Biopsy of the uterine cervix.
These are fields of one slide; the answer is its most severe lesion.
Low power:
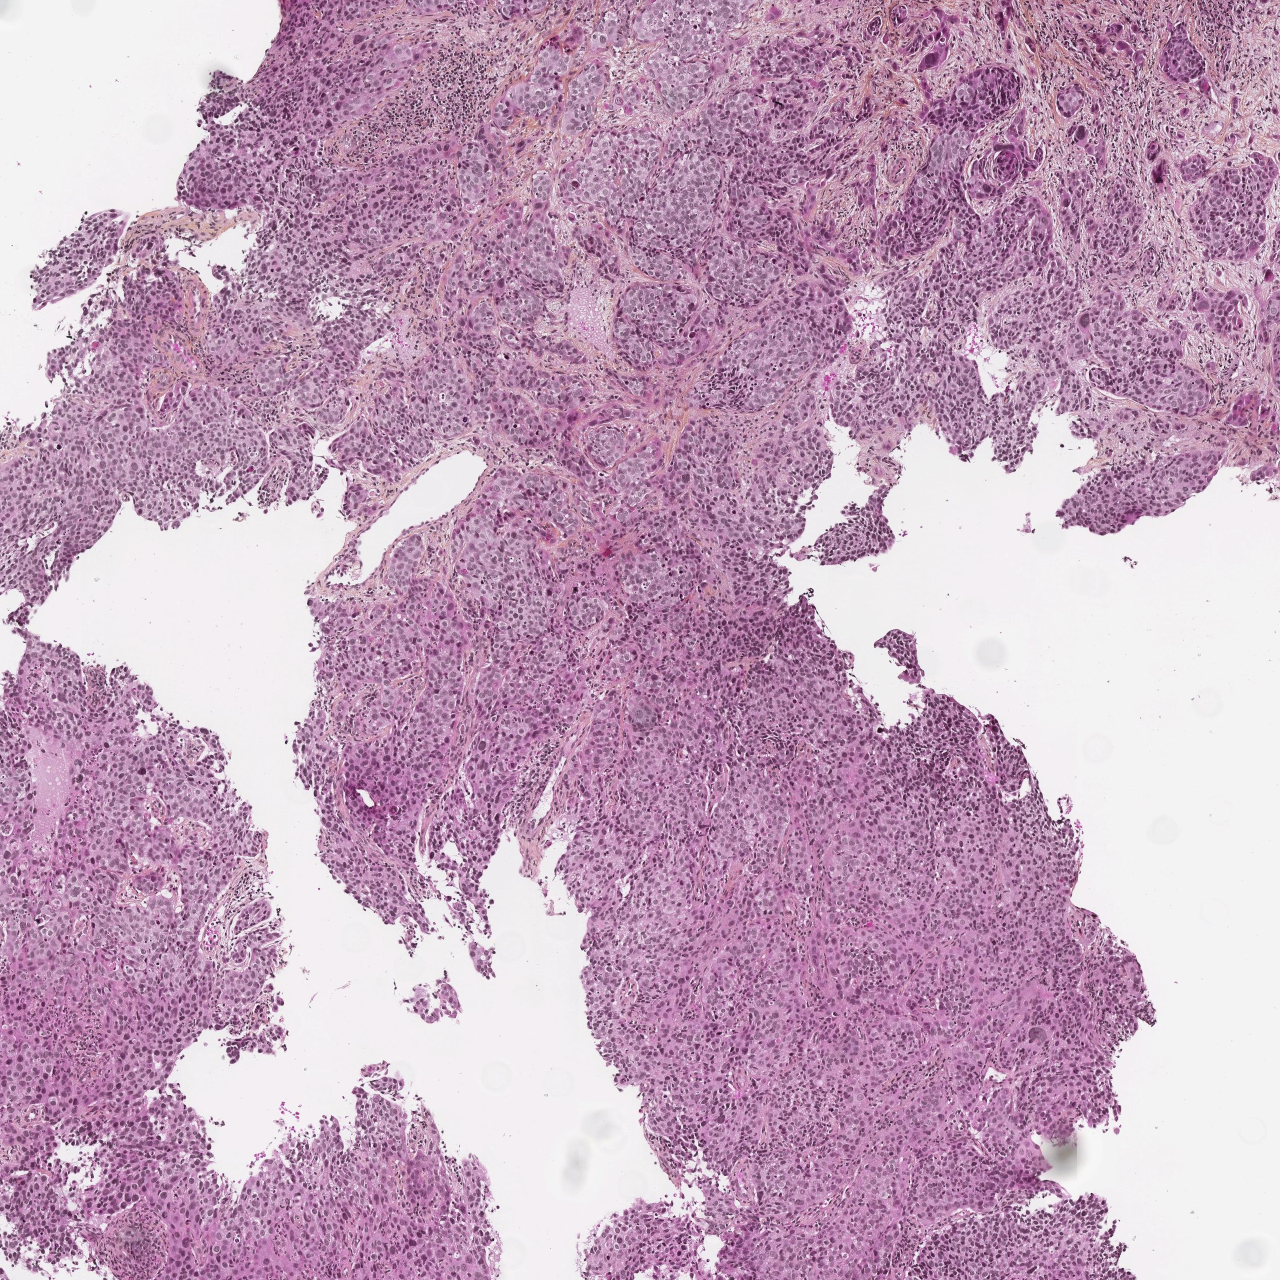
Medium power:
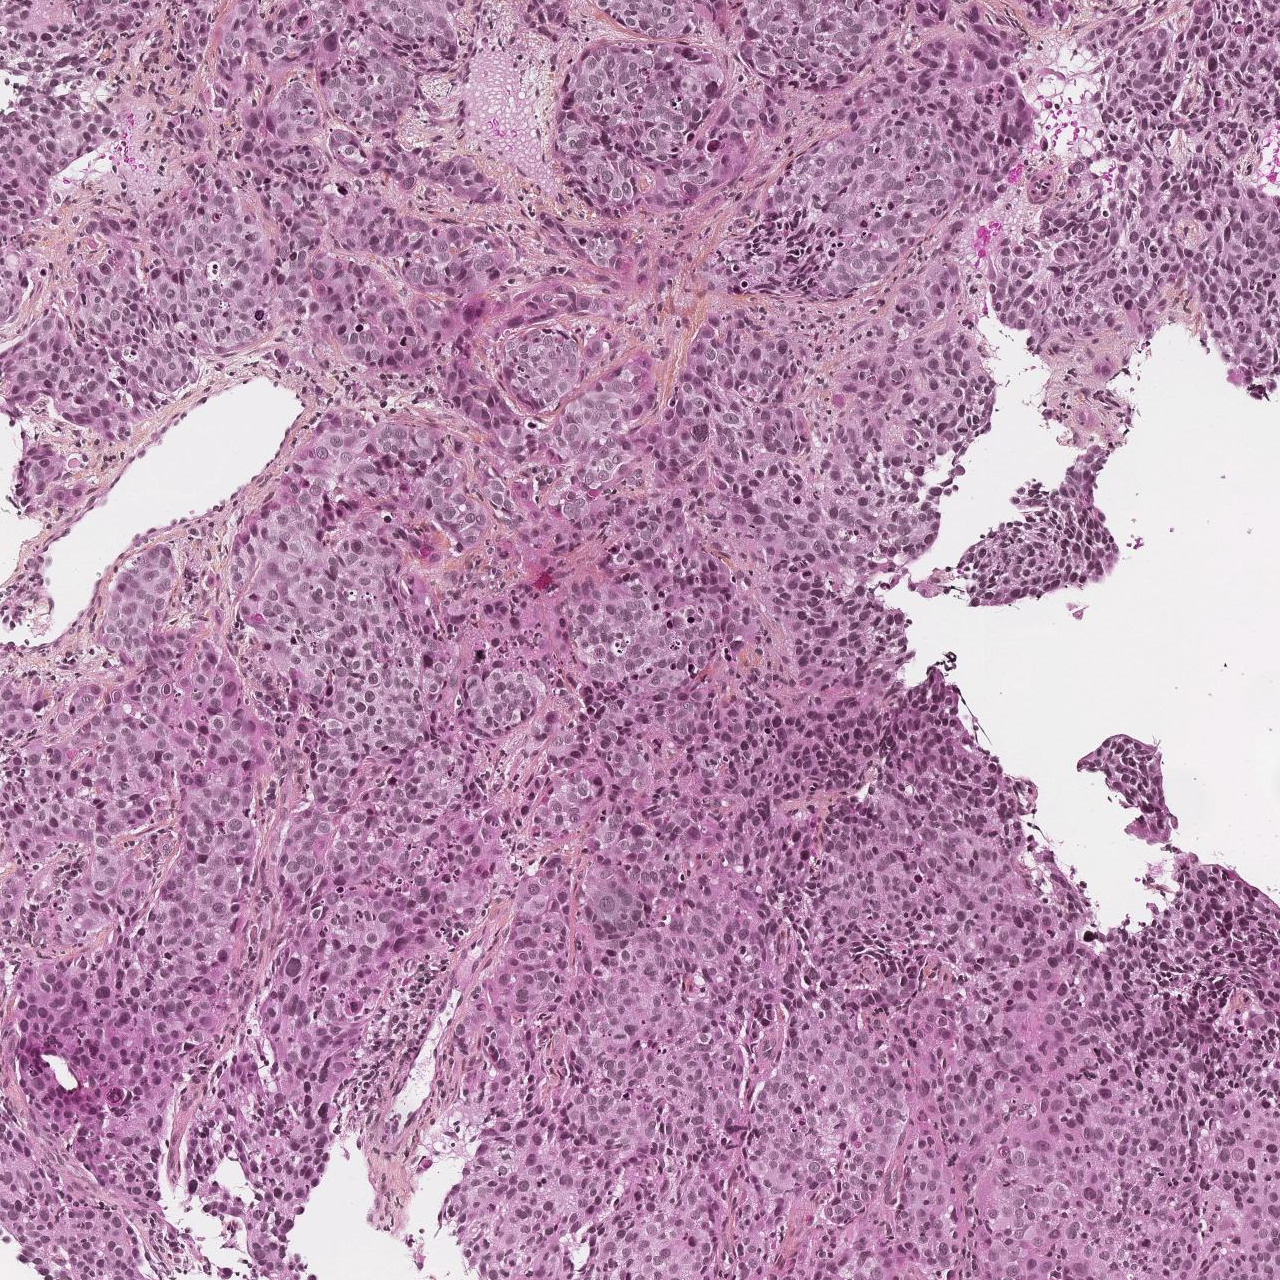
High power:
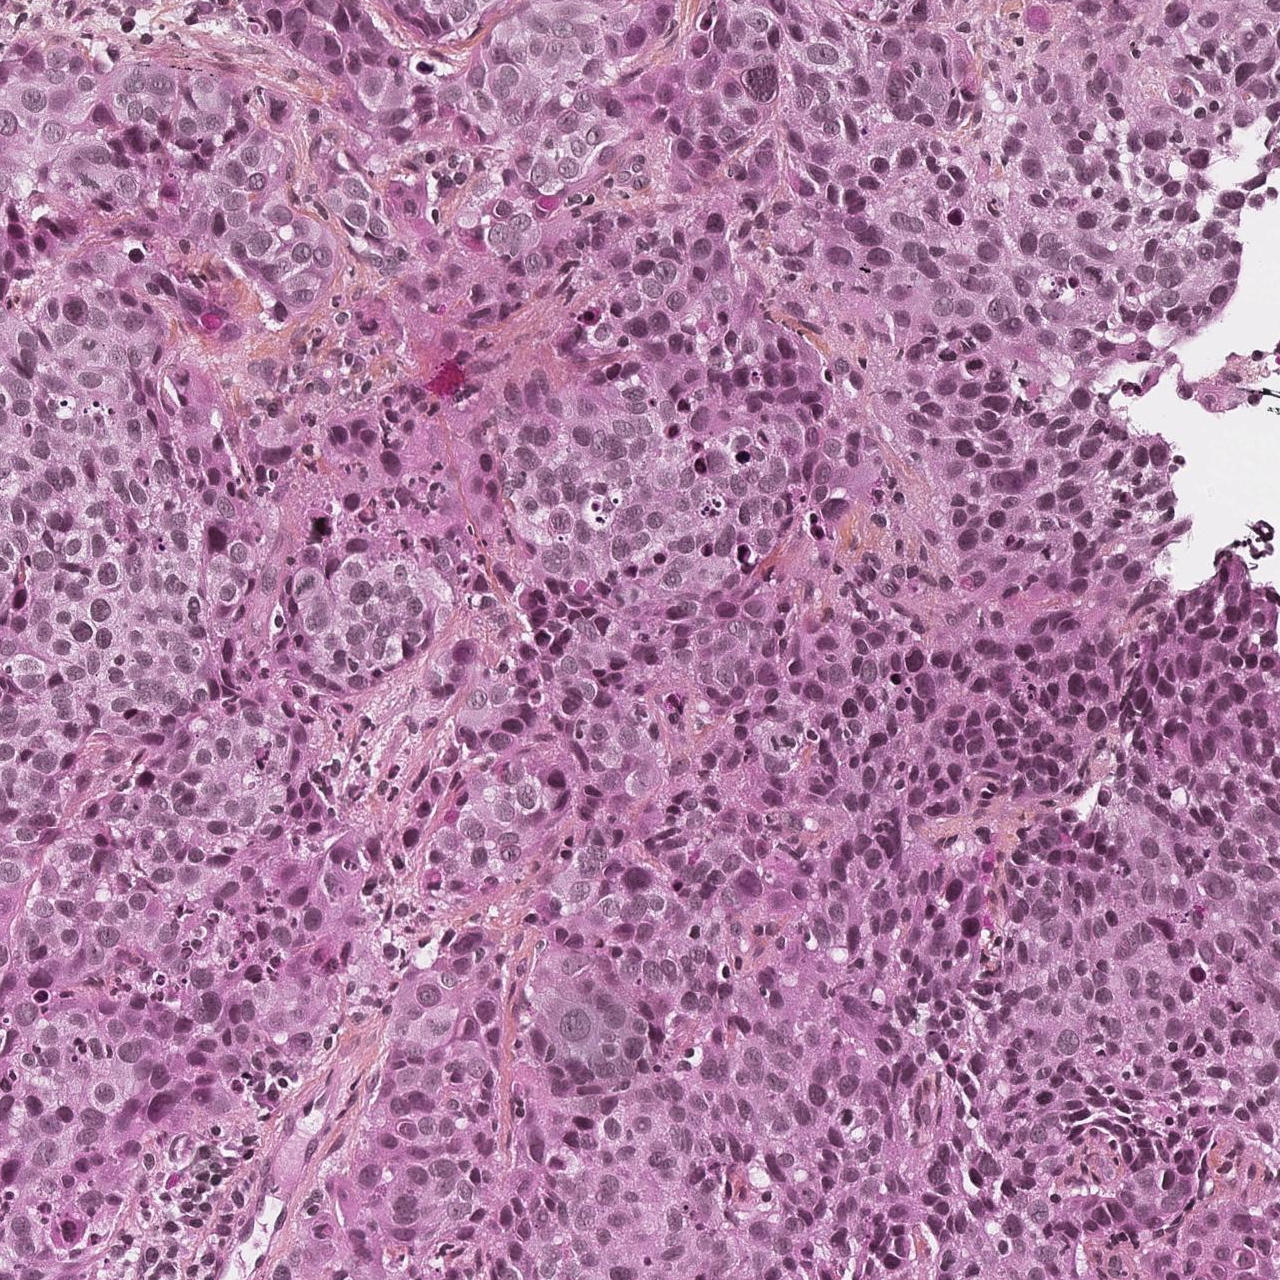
Slide grade: invasive squamous carcinoma.